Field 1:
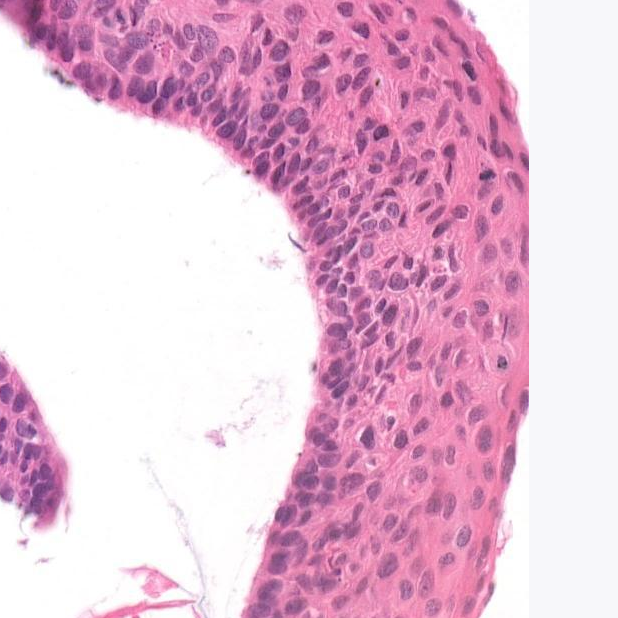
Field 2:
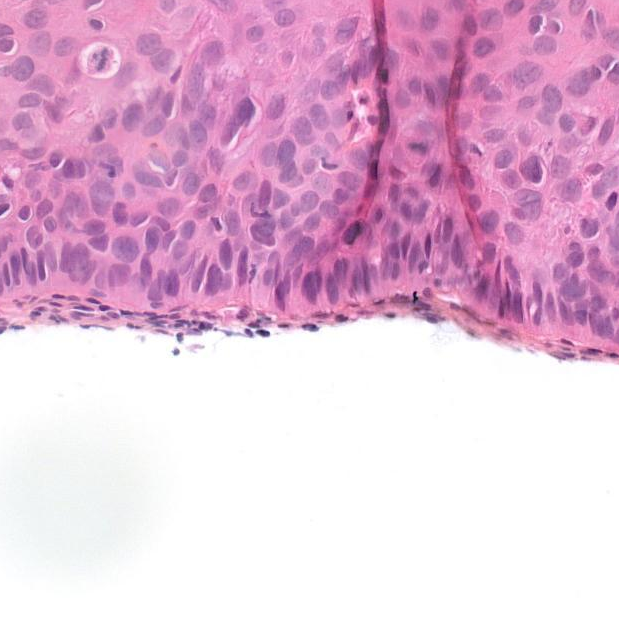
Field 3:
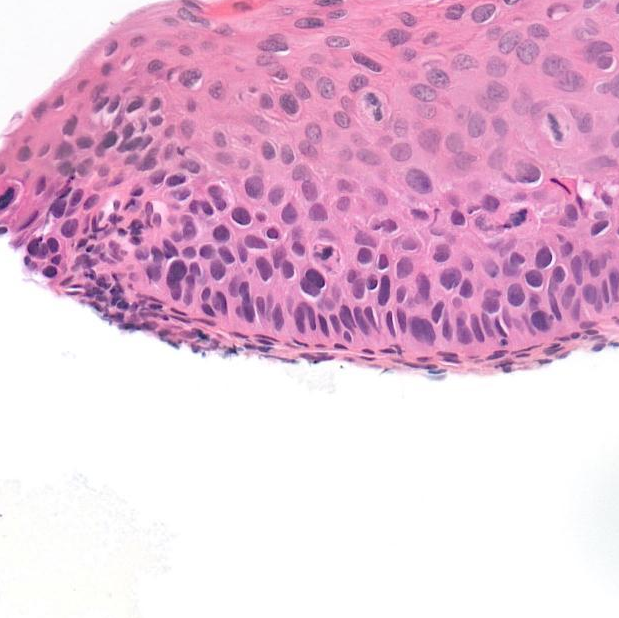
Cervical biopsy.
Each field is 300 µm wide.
Field 1: high-grade squamous intraepithelial lesion.
Field 2: high-grade squamous intraepithelial lesion.
Field 3: high-grade squamous intraepithelial lesion.